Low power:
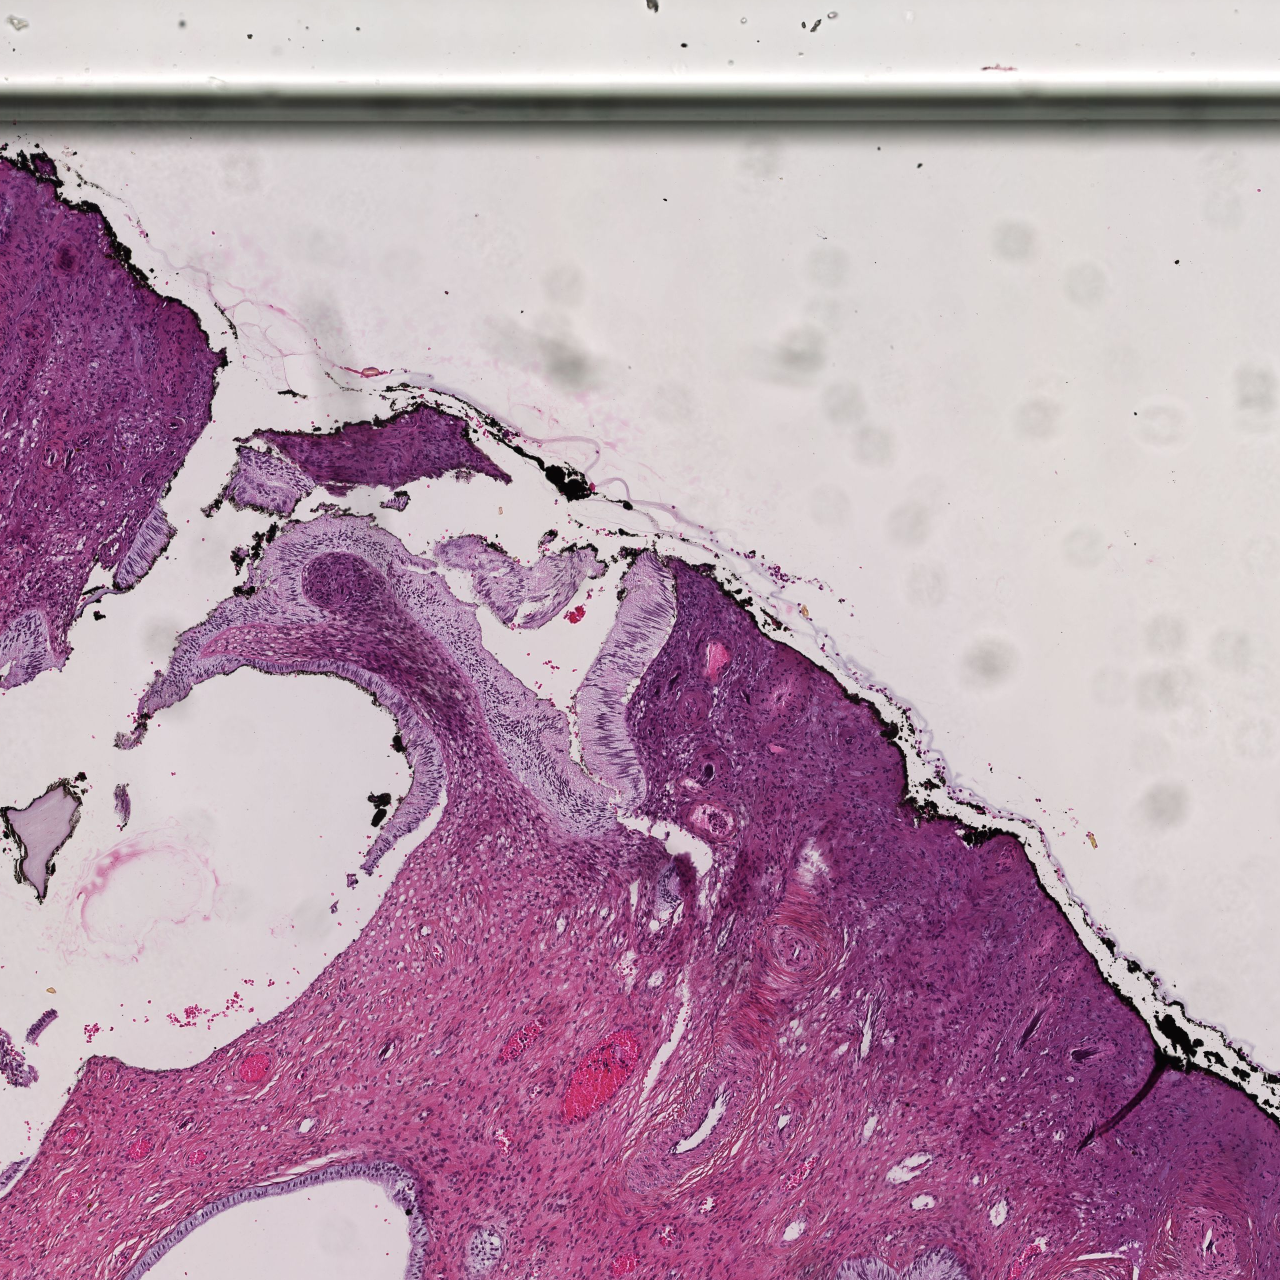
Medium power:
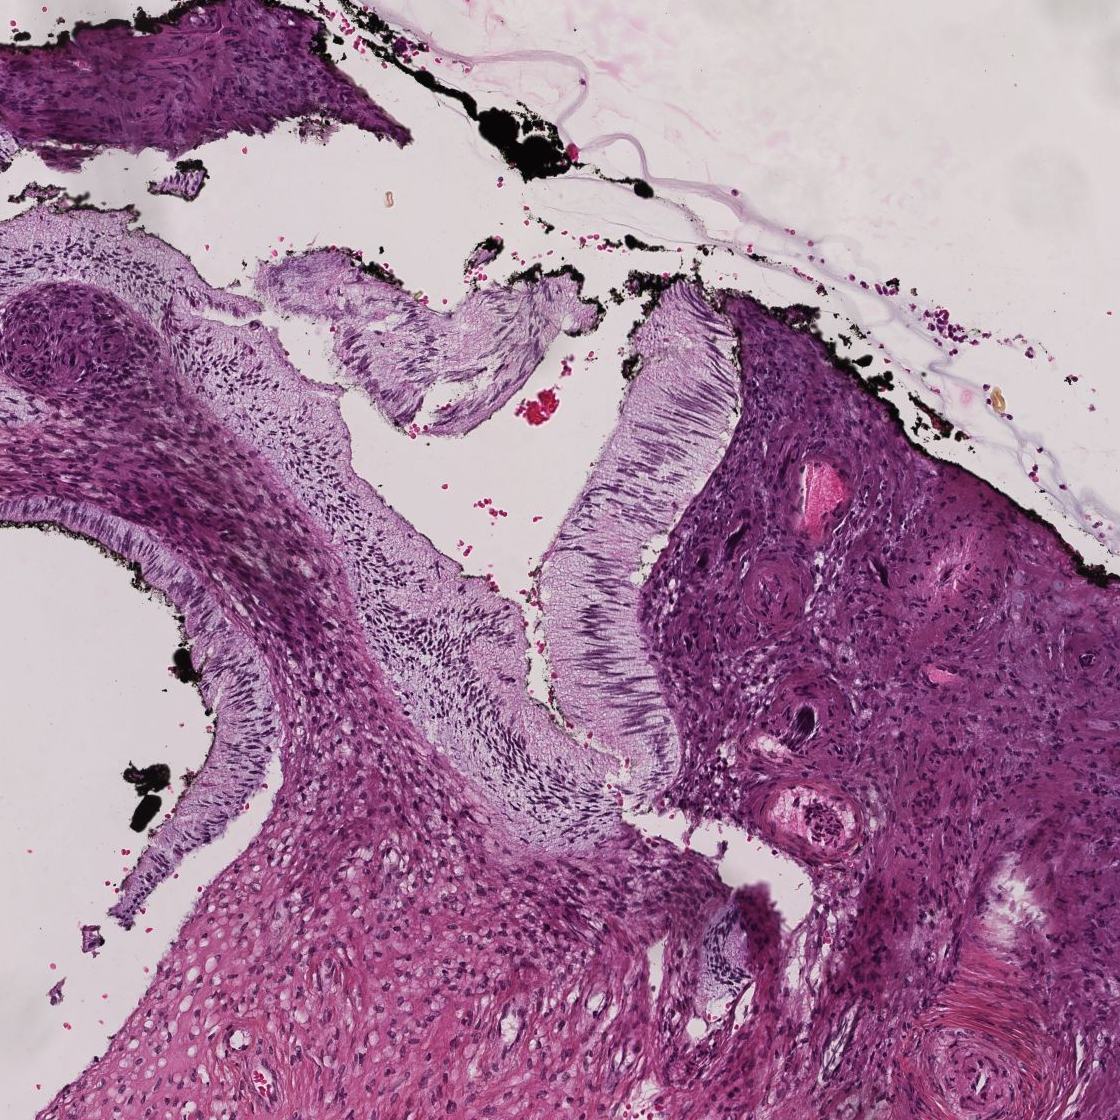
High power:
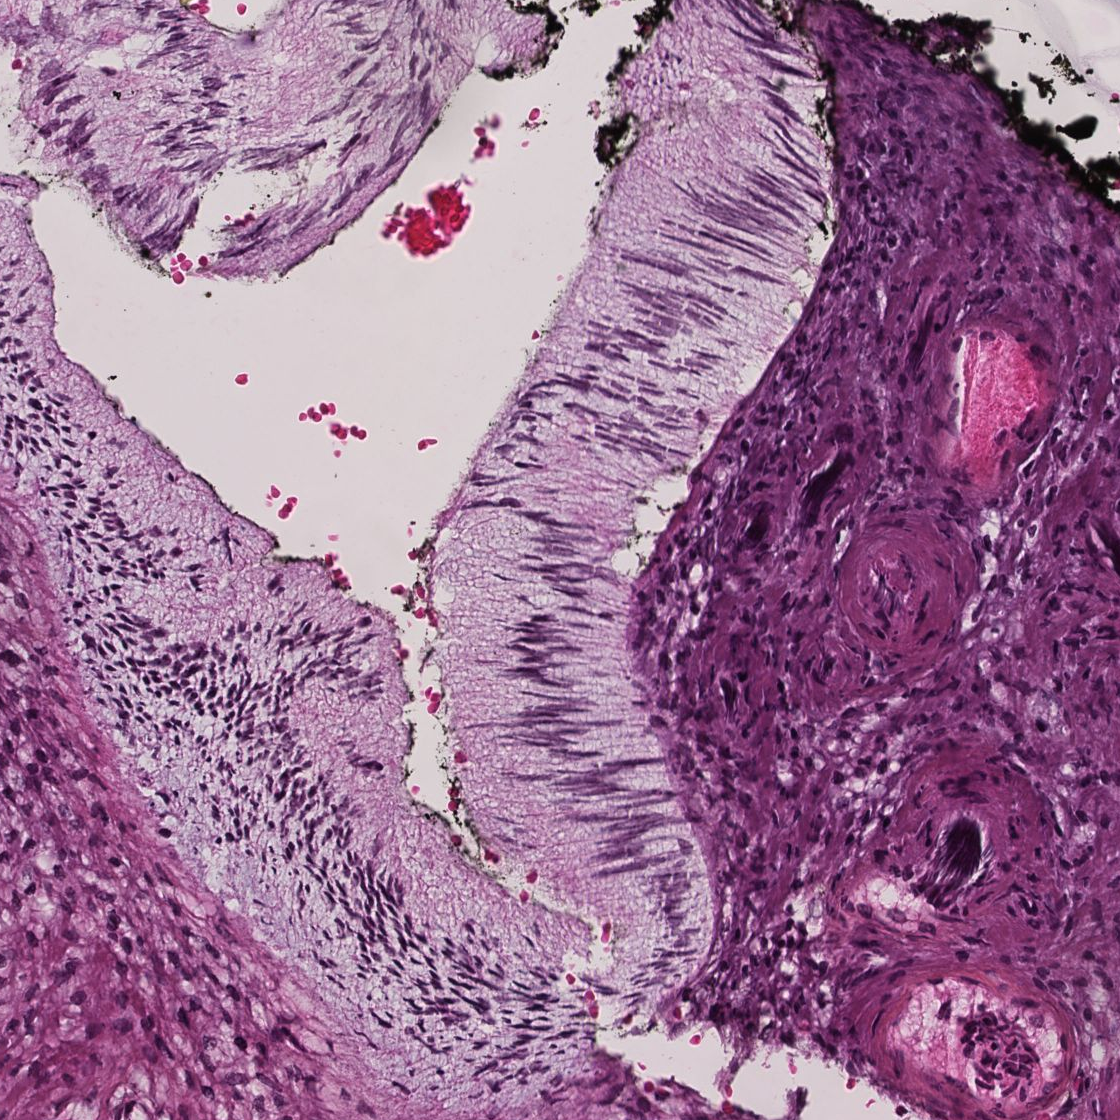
Cervical conization.
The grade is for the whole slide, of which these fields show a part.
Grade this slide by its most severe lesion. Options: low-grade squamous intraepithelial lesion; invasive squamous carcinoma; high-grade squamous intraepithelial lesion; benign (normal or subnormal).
Benign (normal or subnormal).